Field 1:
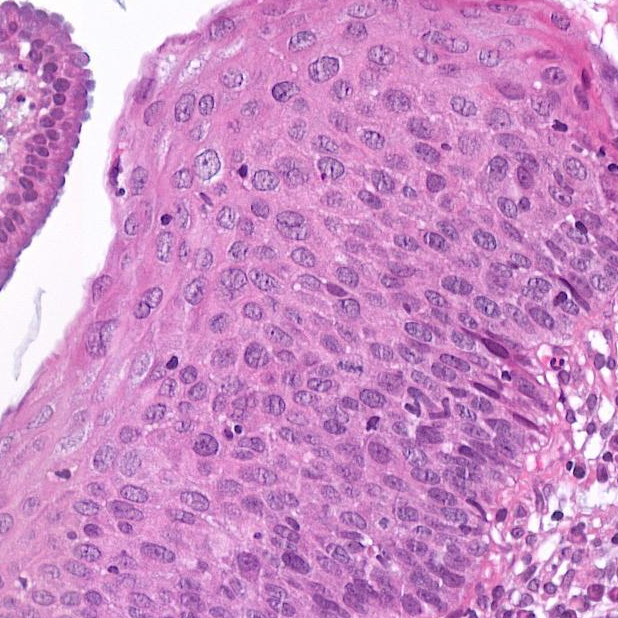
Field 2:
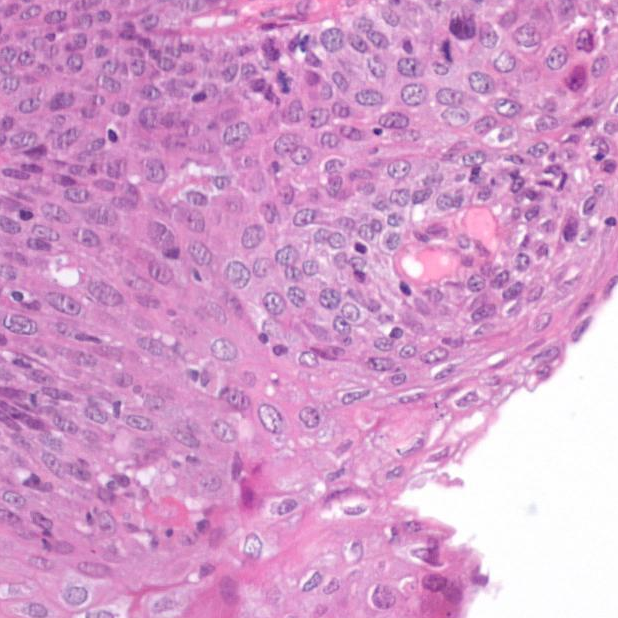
Cervical biopsy.
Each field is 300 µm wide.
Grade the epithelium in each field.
Field 1: high-grade squamous intraepithelial lesion.
Field 2: high-grade squamous intraepithelial lesion.